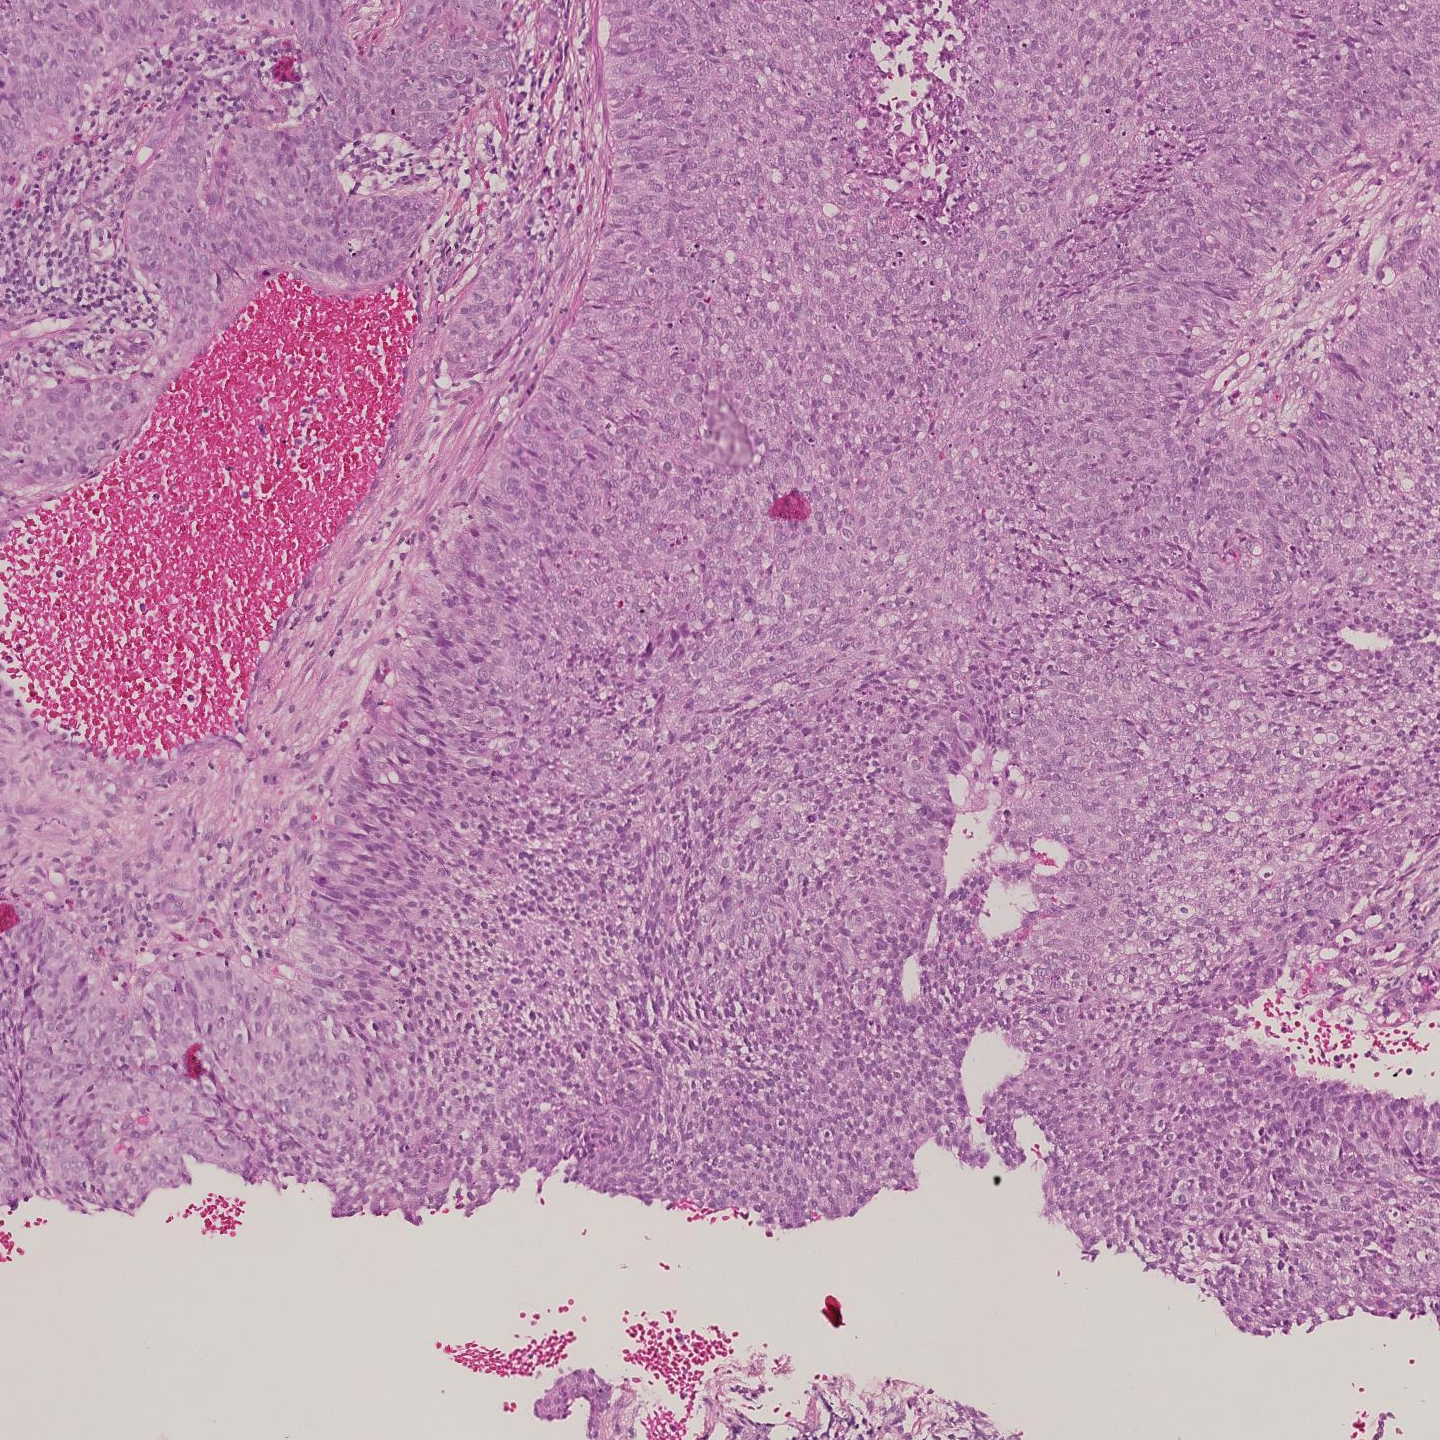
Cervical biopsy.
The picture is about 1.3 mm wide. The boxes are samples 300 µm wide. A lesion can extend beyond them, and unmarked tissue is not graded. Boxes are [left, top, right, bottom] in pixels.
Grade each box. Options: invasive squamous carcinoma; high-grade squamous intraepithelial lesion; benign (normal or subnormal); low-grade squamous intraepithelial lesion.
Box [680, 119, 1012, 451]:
Invasive squamous carcinoma.
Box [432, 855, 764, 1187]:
Invasive squamous carcinoma.